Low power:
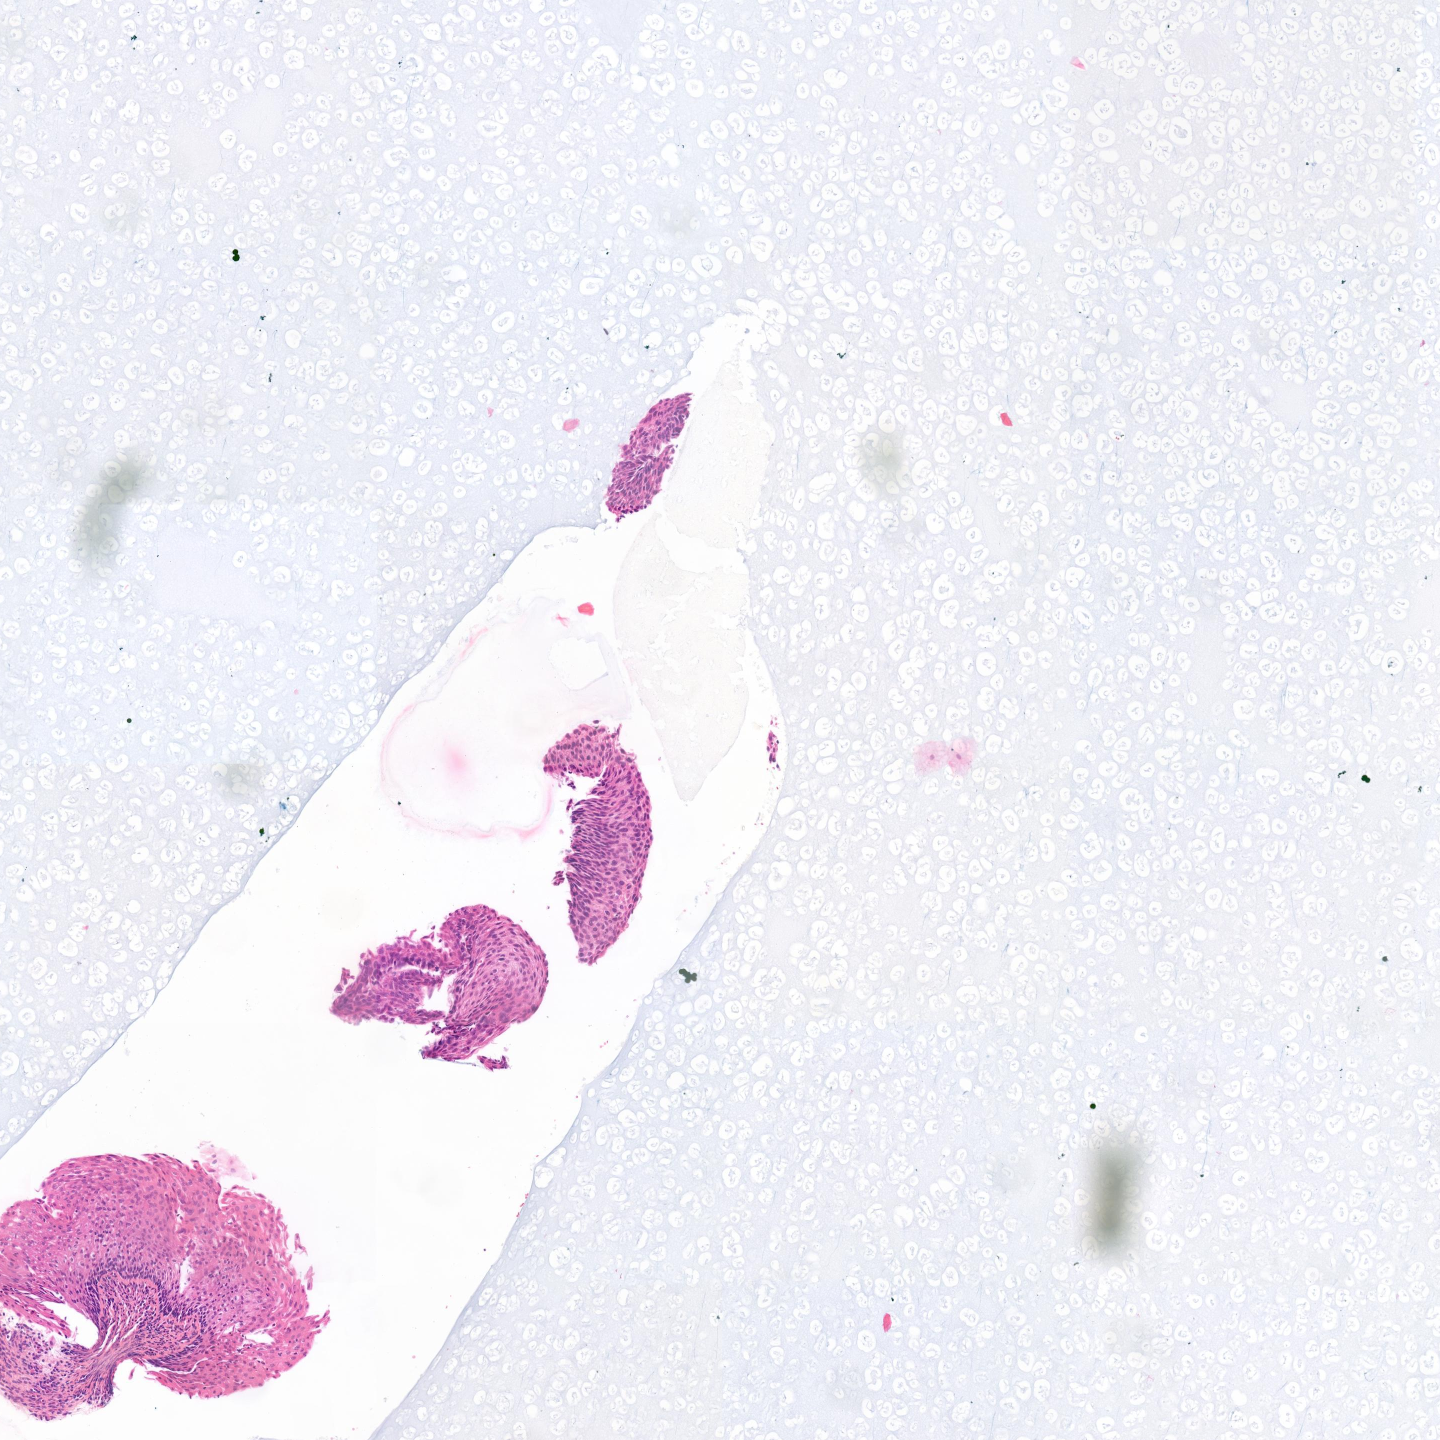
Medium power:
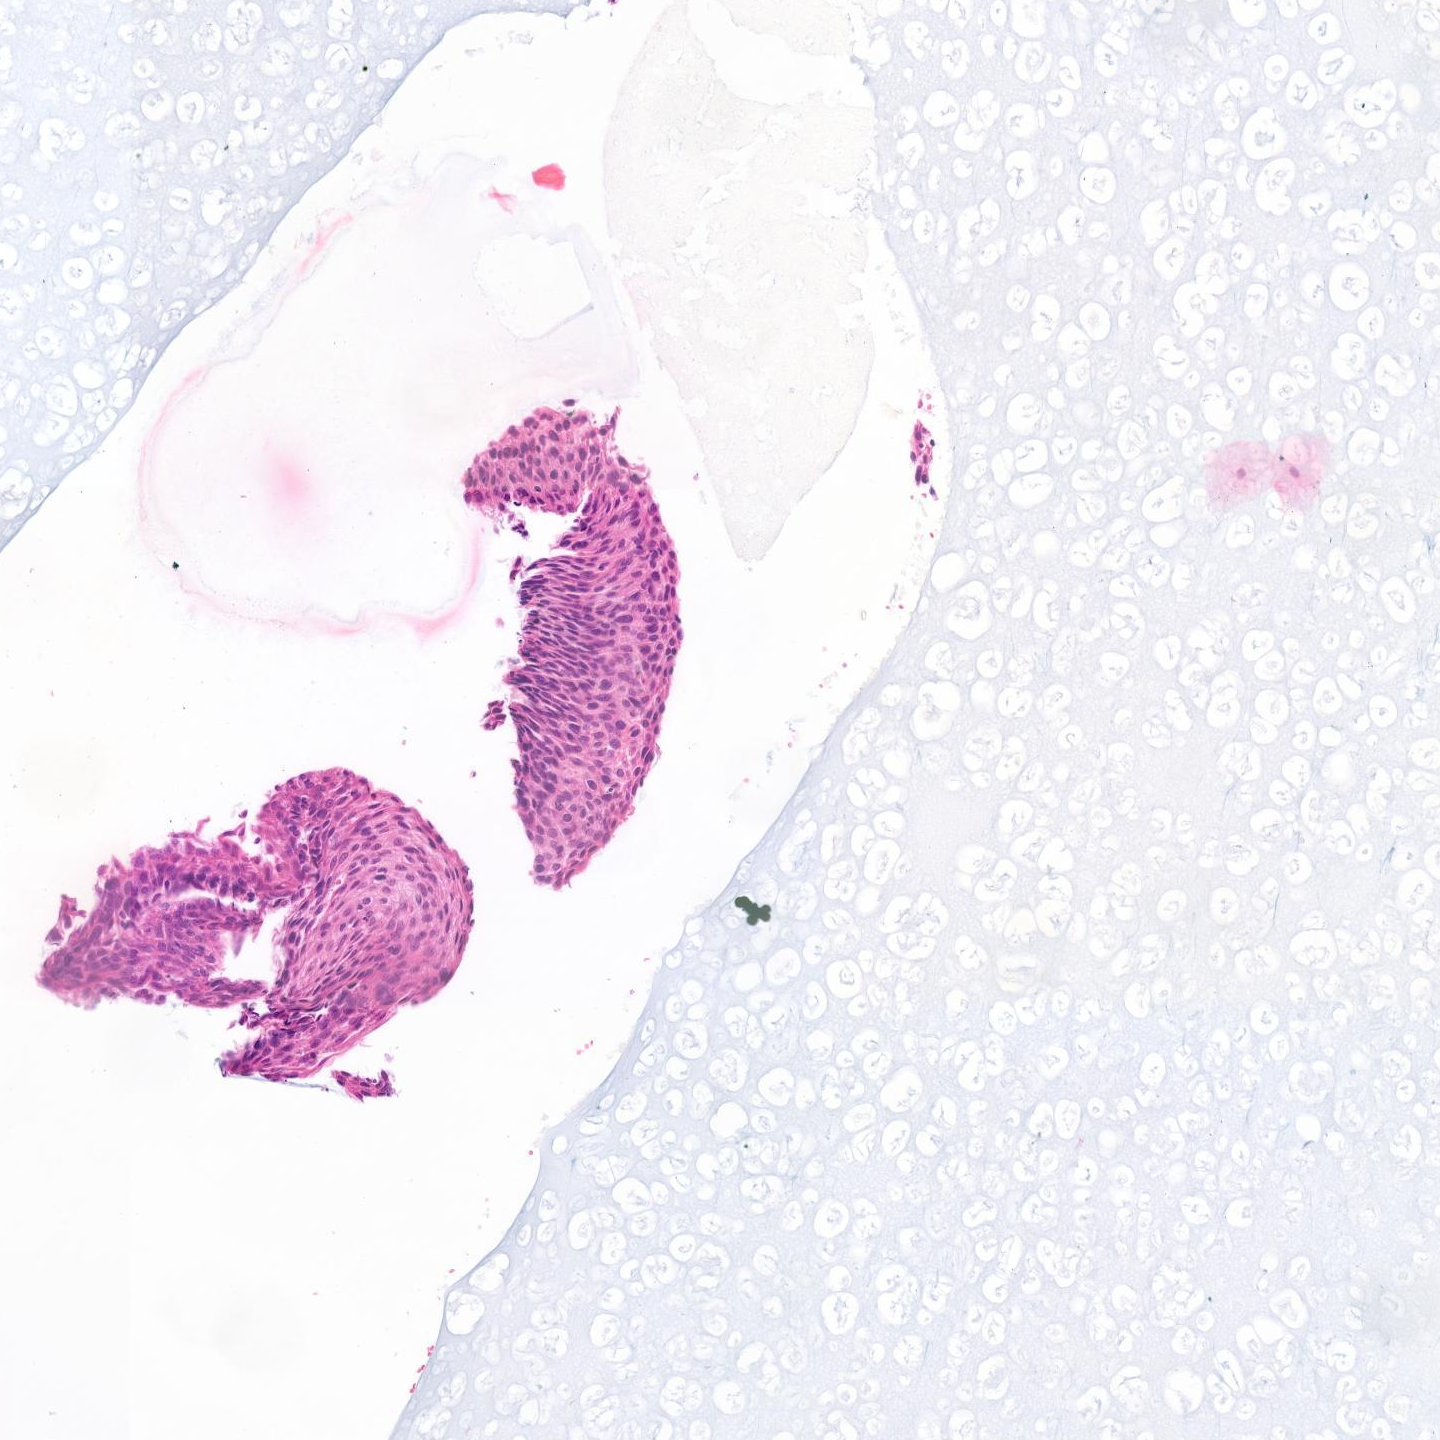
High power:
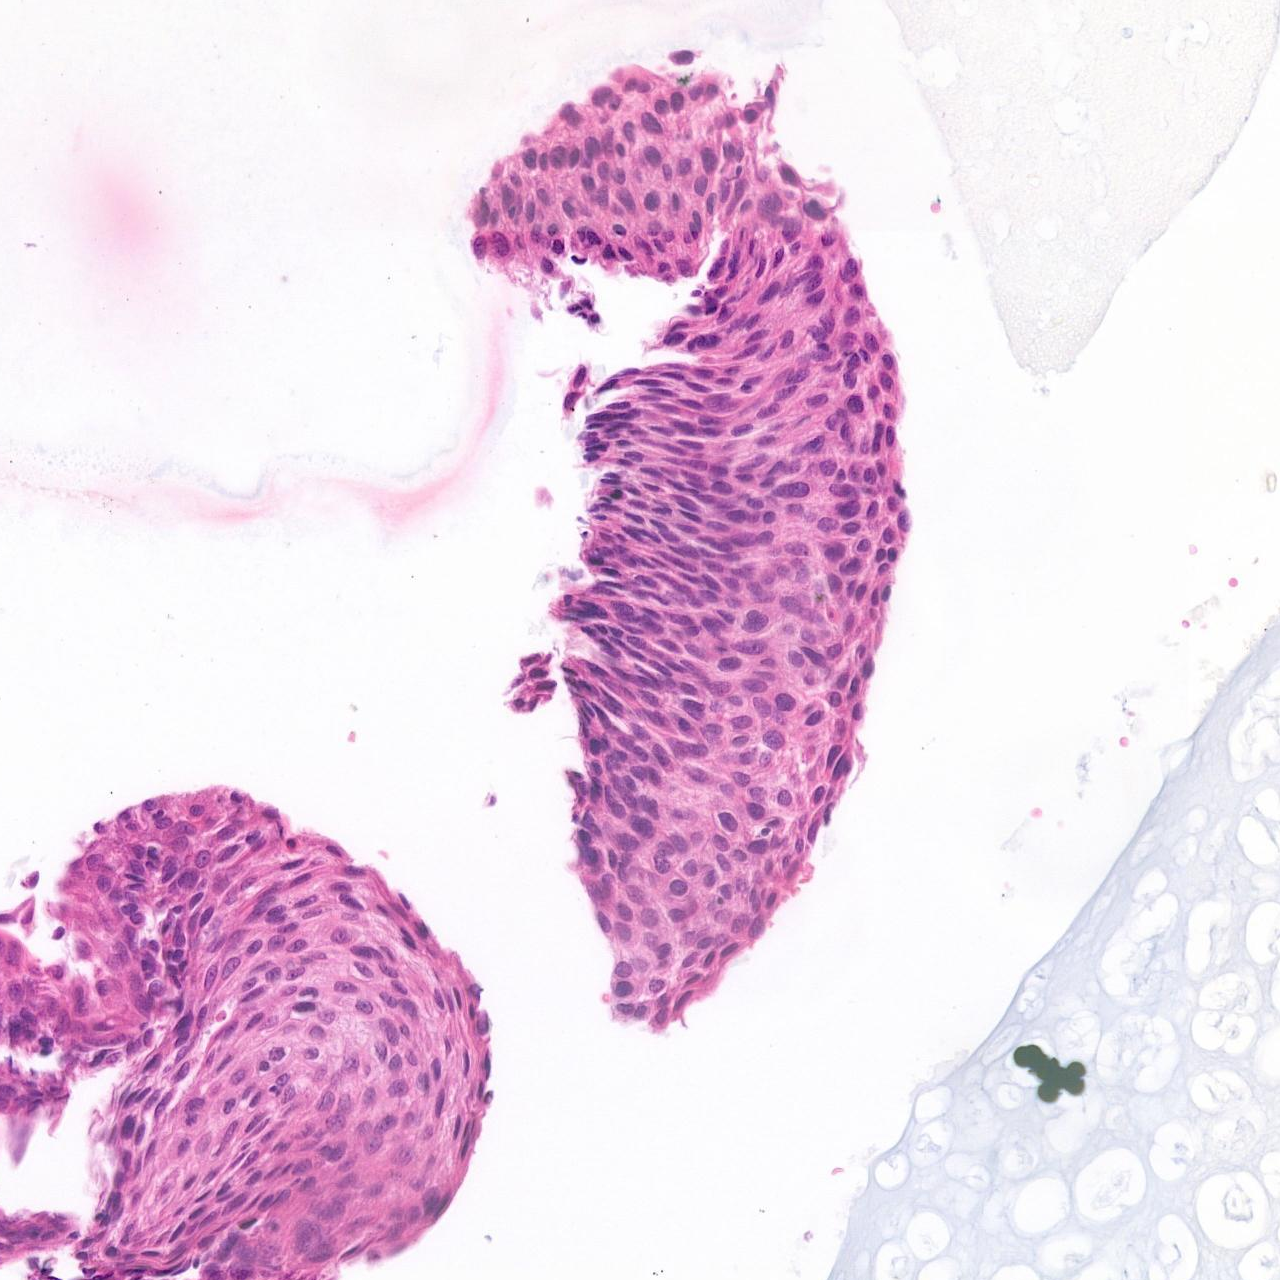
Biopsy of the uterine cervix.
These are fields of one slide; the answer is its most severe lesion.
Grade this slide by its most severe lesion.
Slide grade: high-grade squamous intraepithelial lesion.